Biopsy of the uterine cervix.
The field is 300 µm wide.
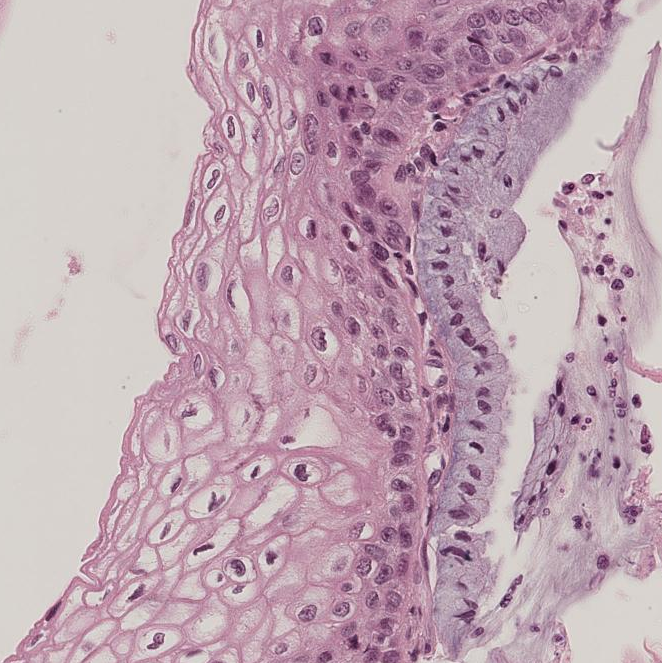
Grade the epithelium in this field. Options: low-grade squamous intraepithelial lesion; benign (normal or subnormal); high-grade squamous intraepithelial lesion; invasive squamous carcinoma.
Low-grade squamous intraepithelial lesion.